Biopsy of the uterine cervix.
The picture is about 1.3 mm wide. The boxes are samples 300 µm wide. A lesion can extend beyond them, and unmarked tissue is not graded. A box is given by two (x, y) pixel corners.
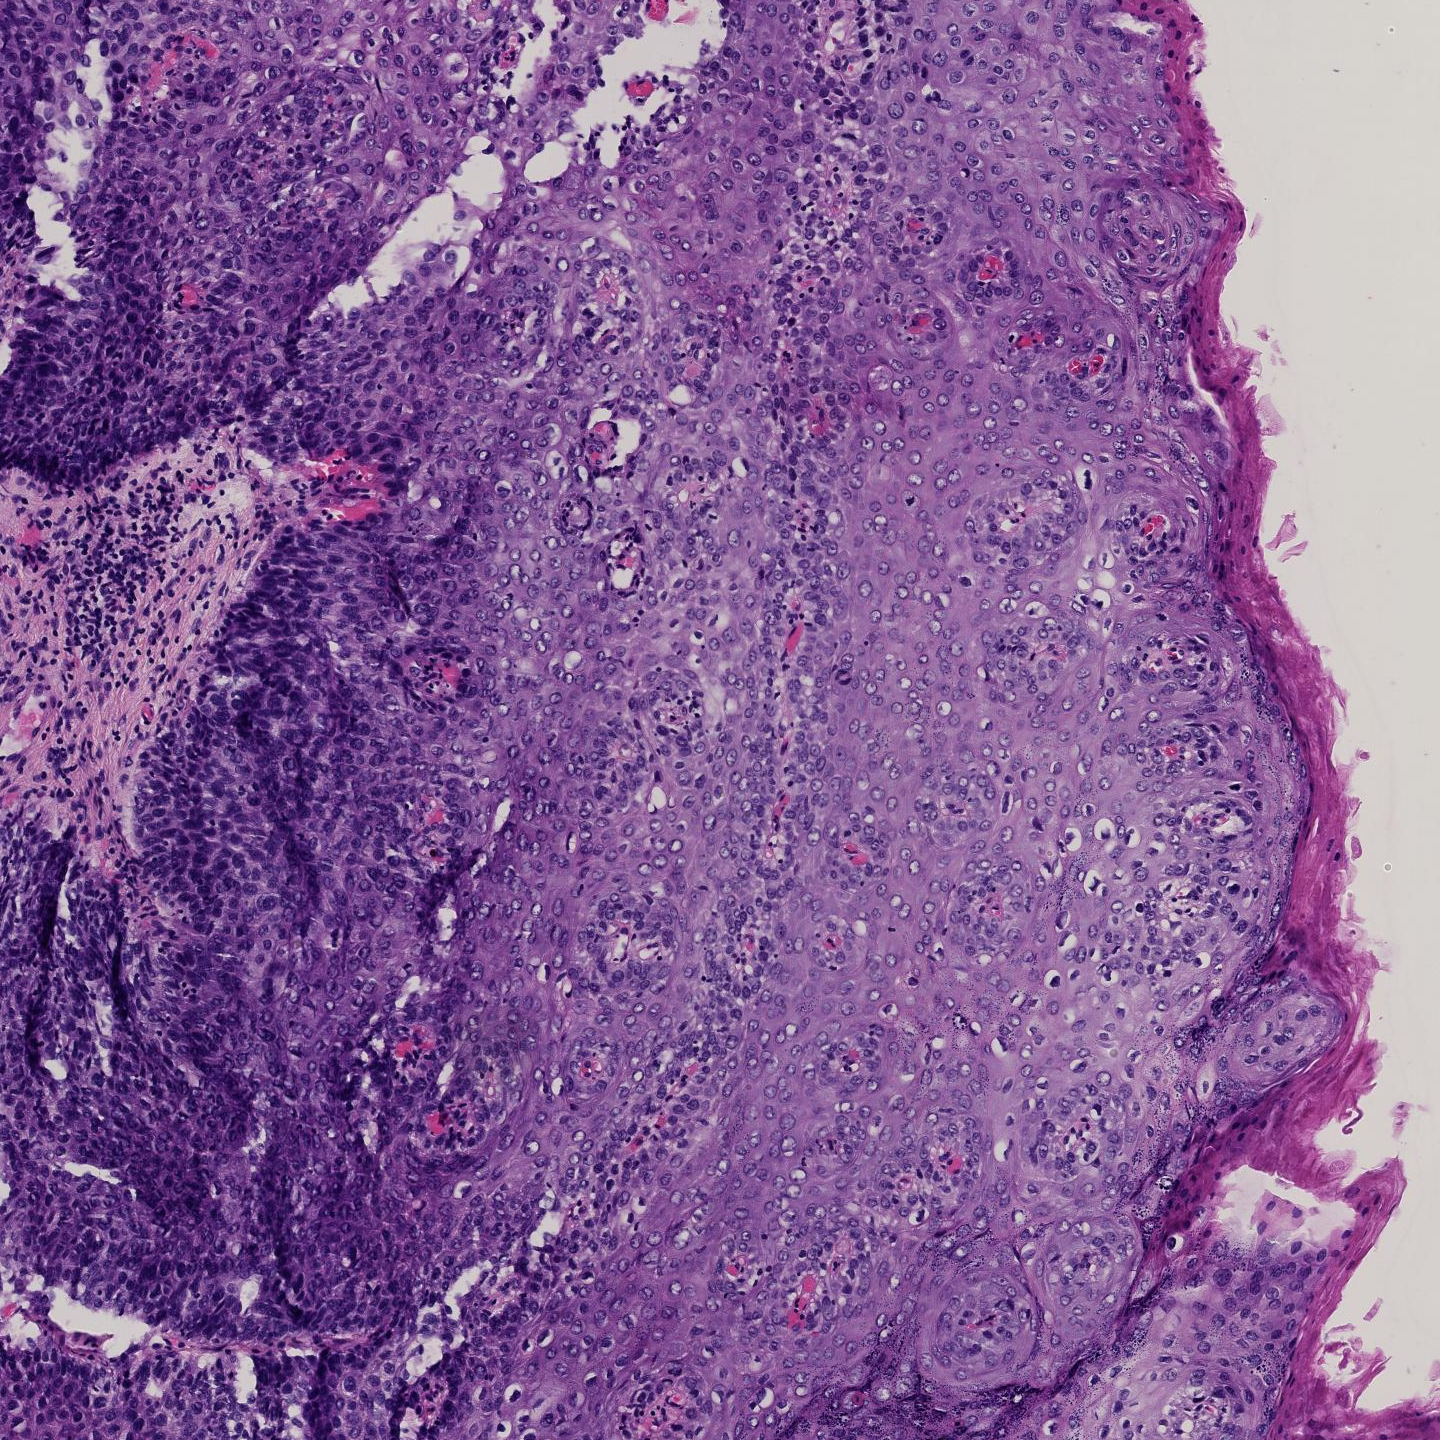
HSIL (high-grade squamous intraepithelial lesion): (48, 571)-(379, 902); (689, 507)-(1020, 838)